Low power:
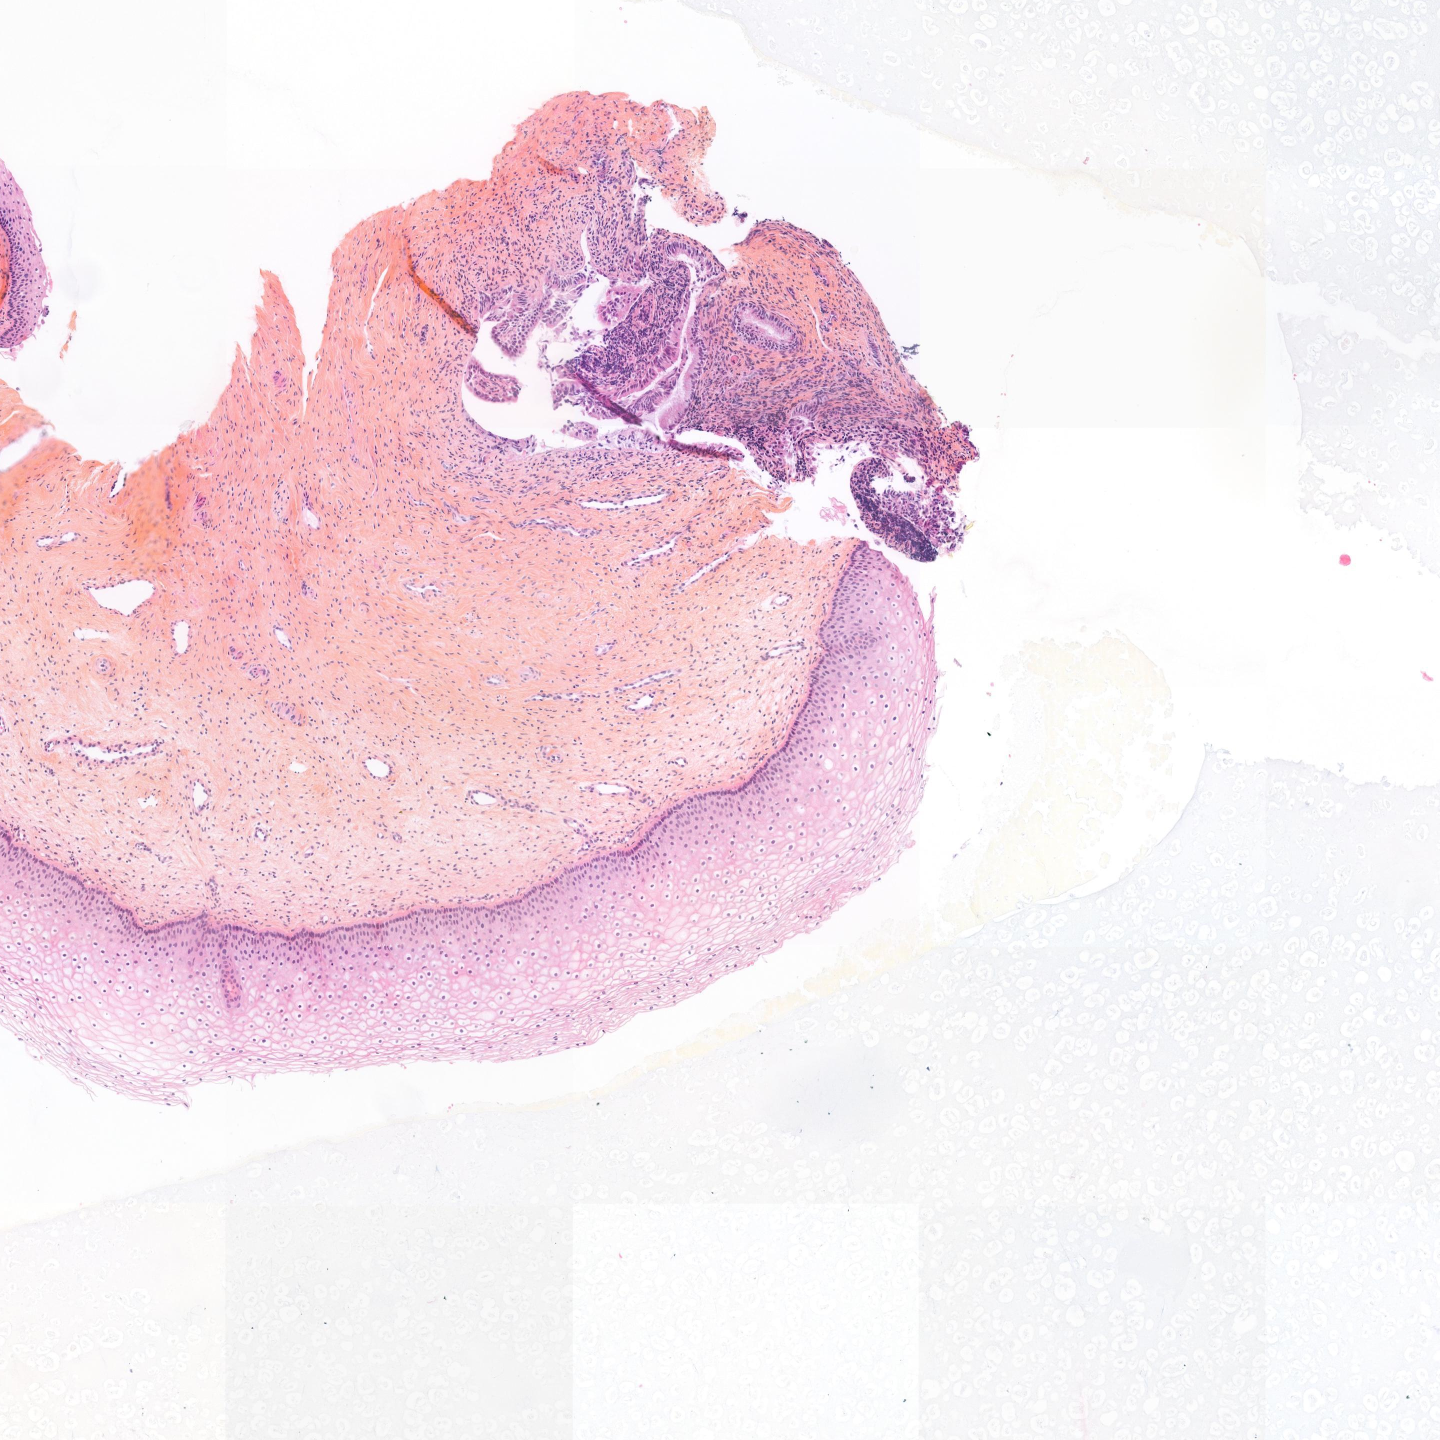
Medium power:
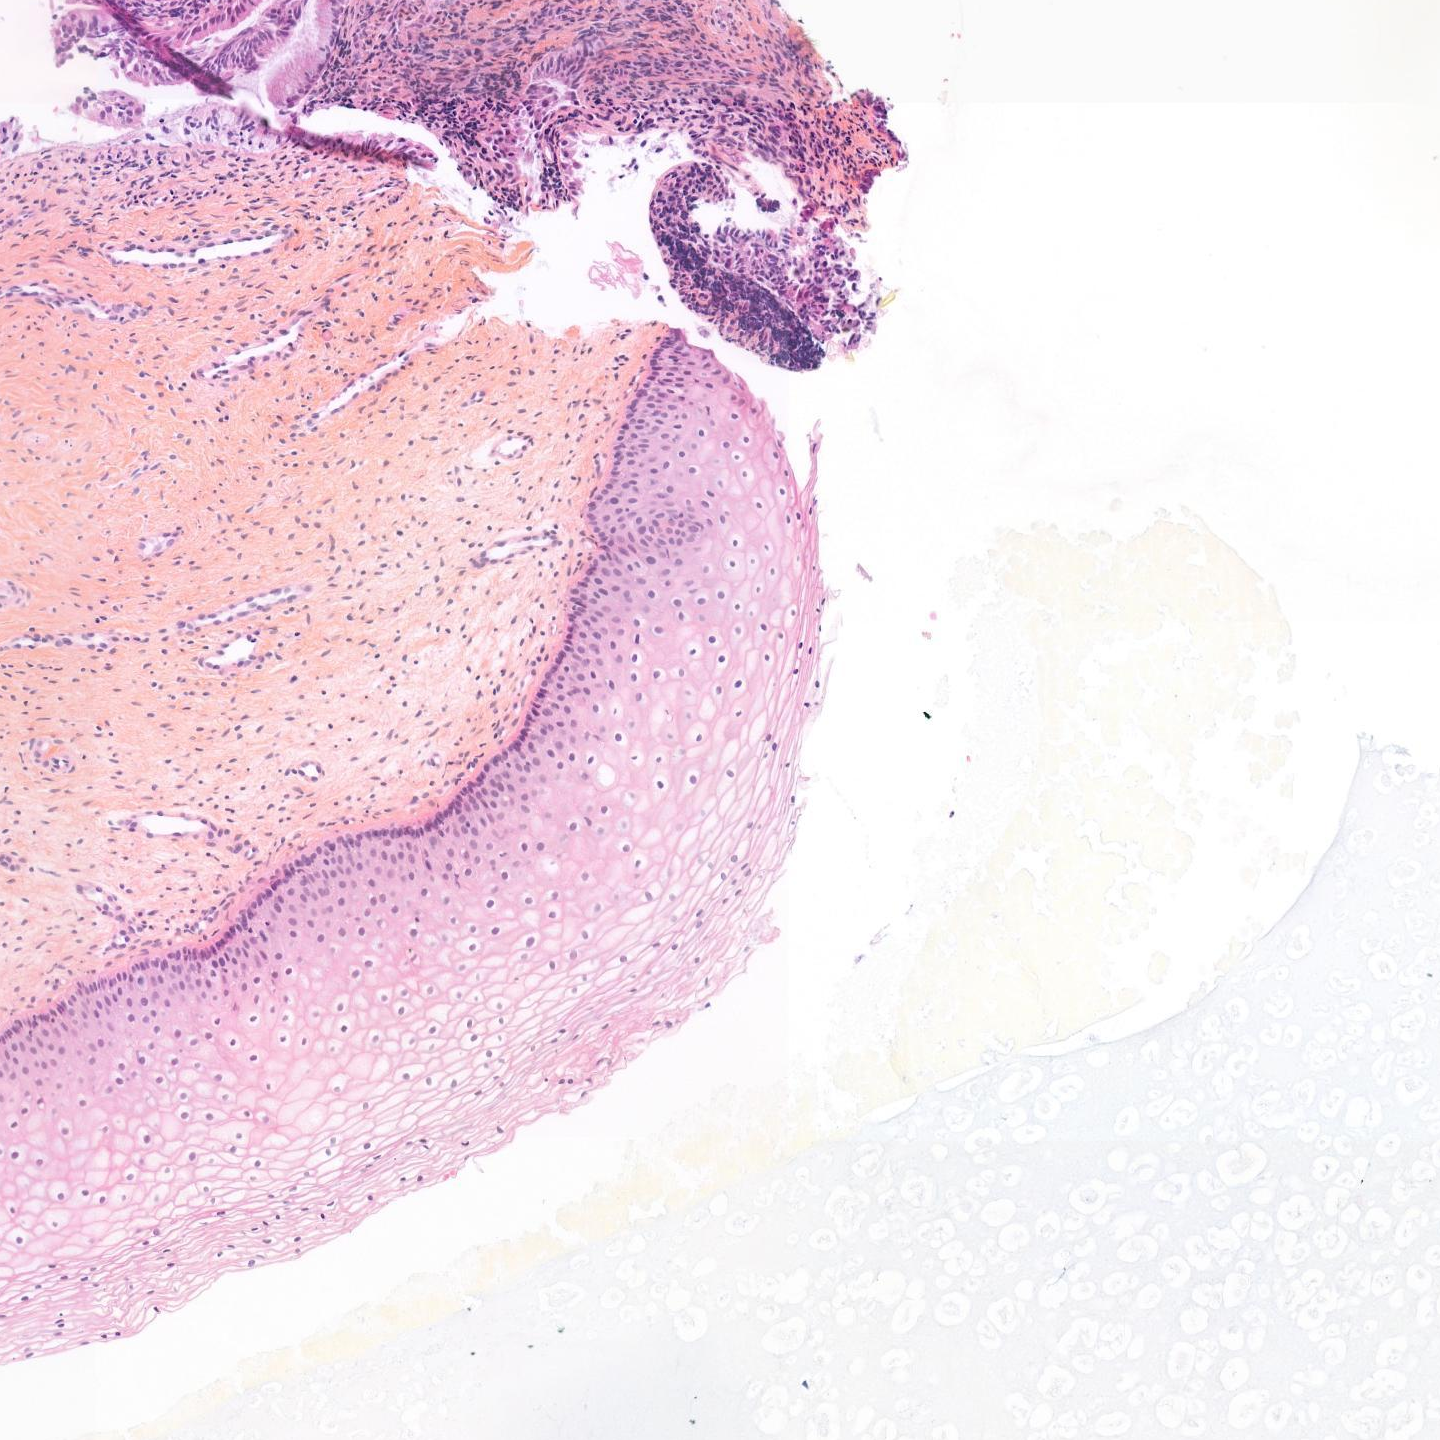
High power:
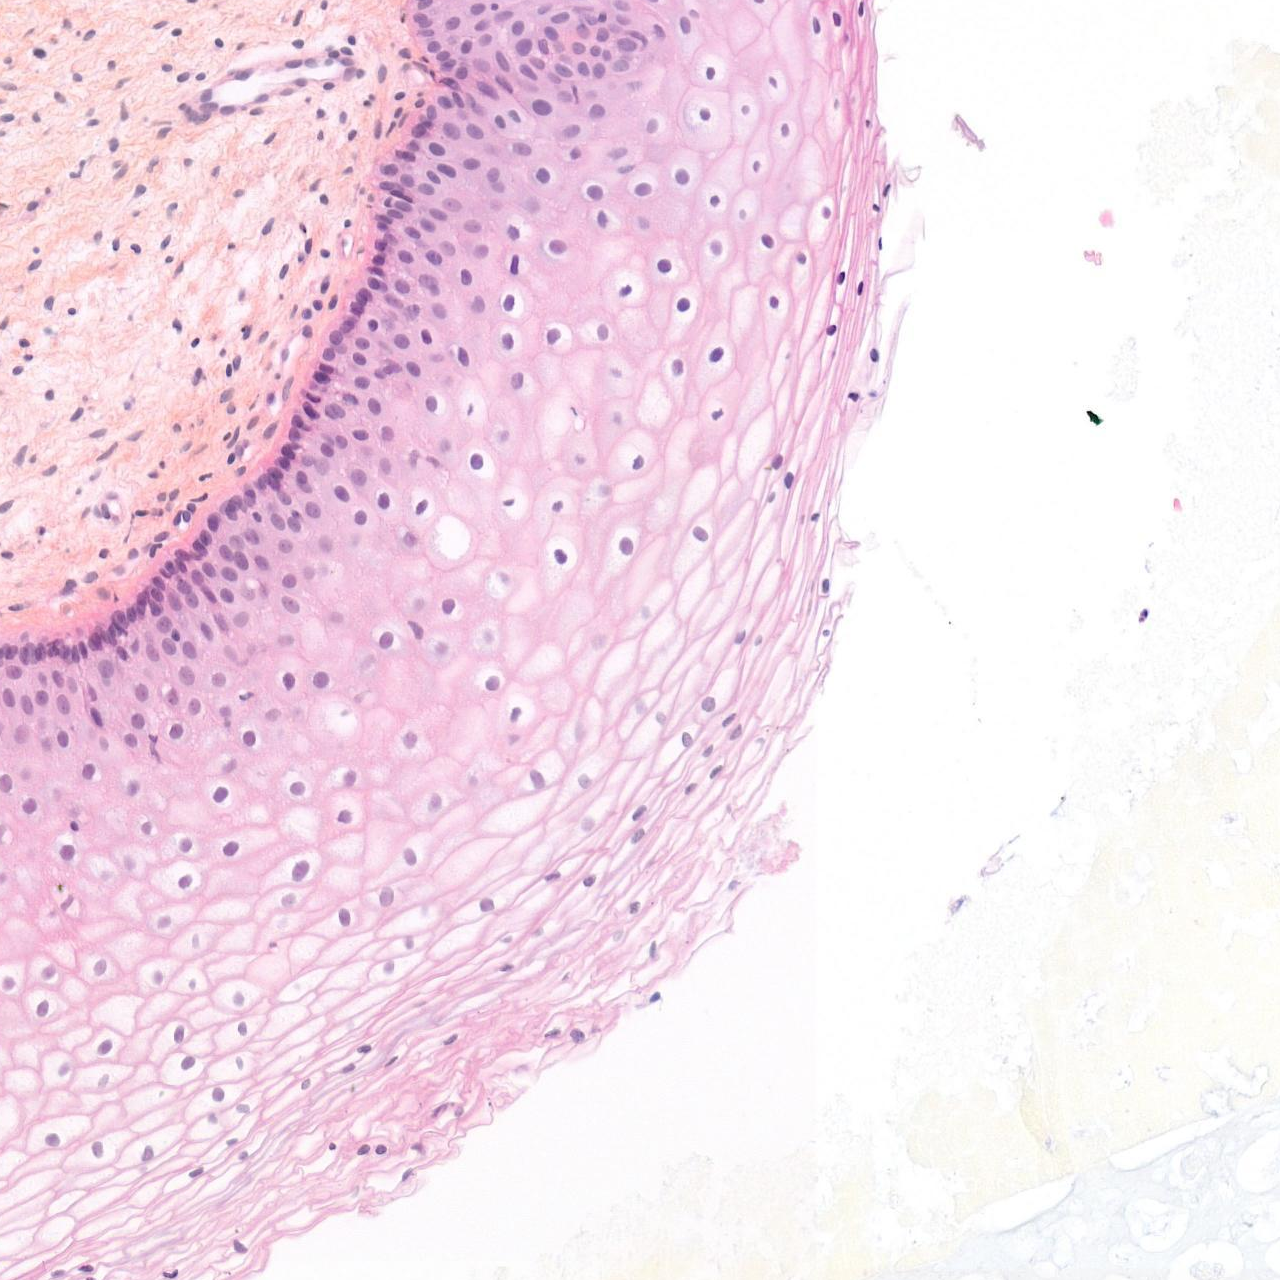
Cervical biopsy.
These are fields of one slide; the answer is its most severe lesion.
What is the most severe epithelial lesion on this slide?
Most severe finding on the slide: benign.